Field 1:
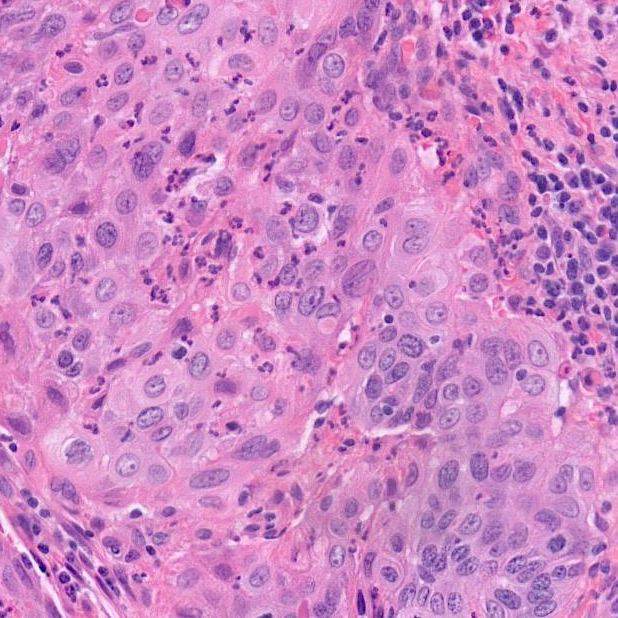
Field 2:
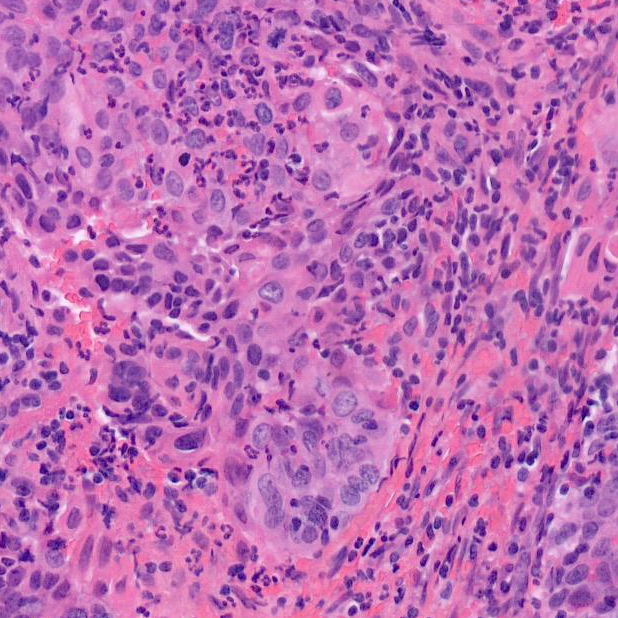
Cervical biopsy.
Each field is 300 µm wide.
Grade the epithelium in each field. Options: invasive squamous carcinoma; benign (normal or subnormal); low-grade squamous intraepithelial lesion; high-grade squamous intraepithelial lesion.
Field 1: invasive squamous carcinoma.
Field 2: invasive squamous carcinoma.